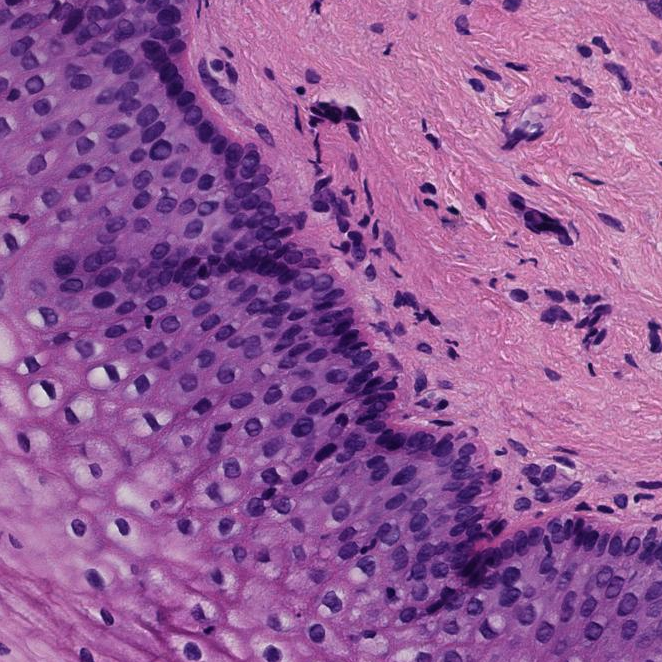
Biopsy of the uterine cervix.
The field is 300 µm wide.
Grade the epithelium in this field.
Benign.